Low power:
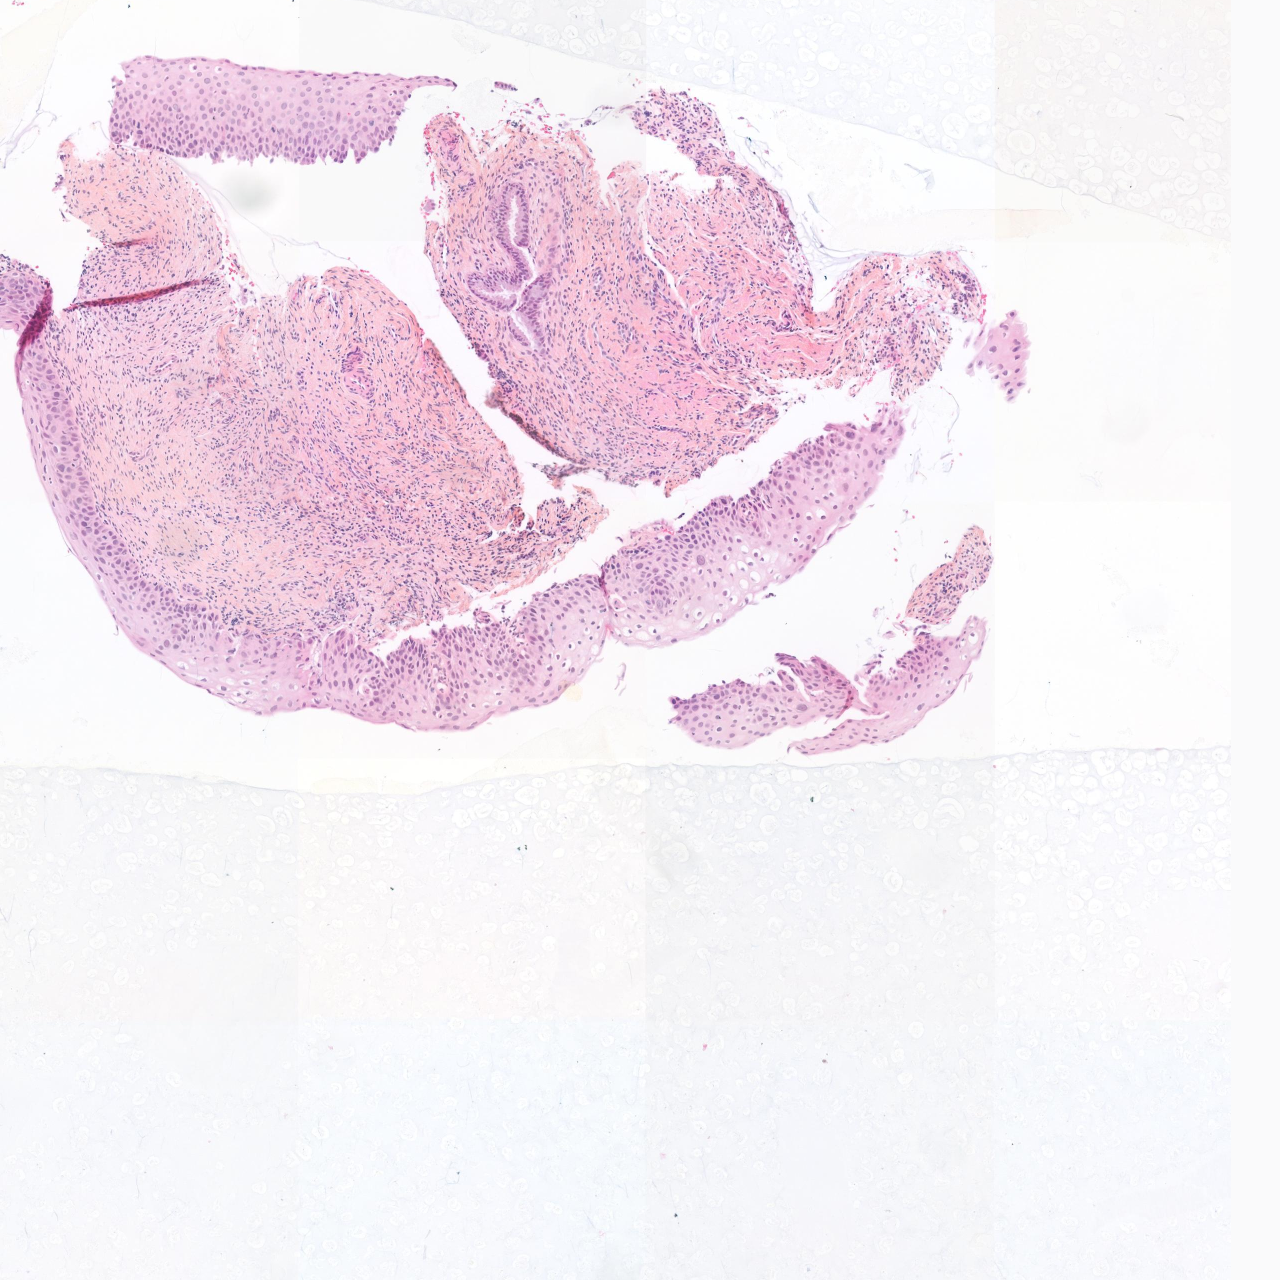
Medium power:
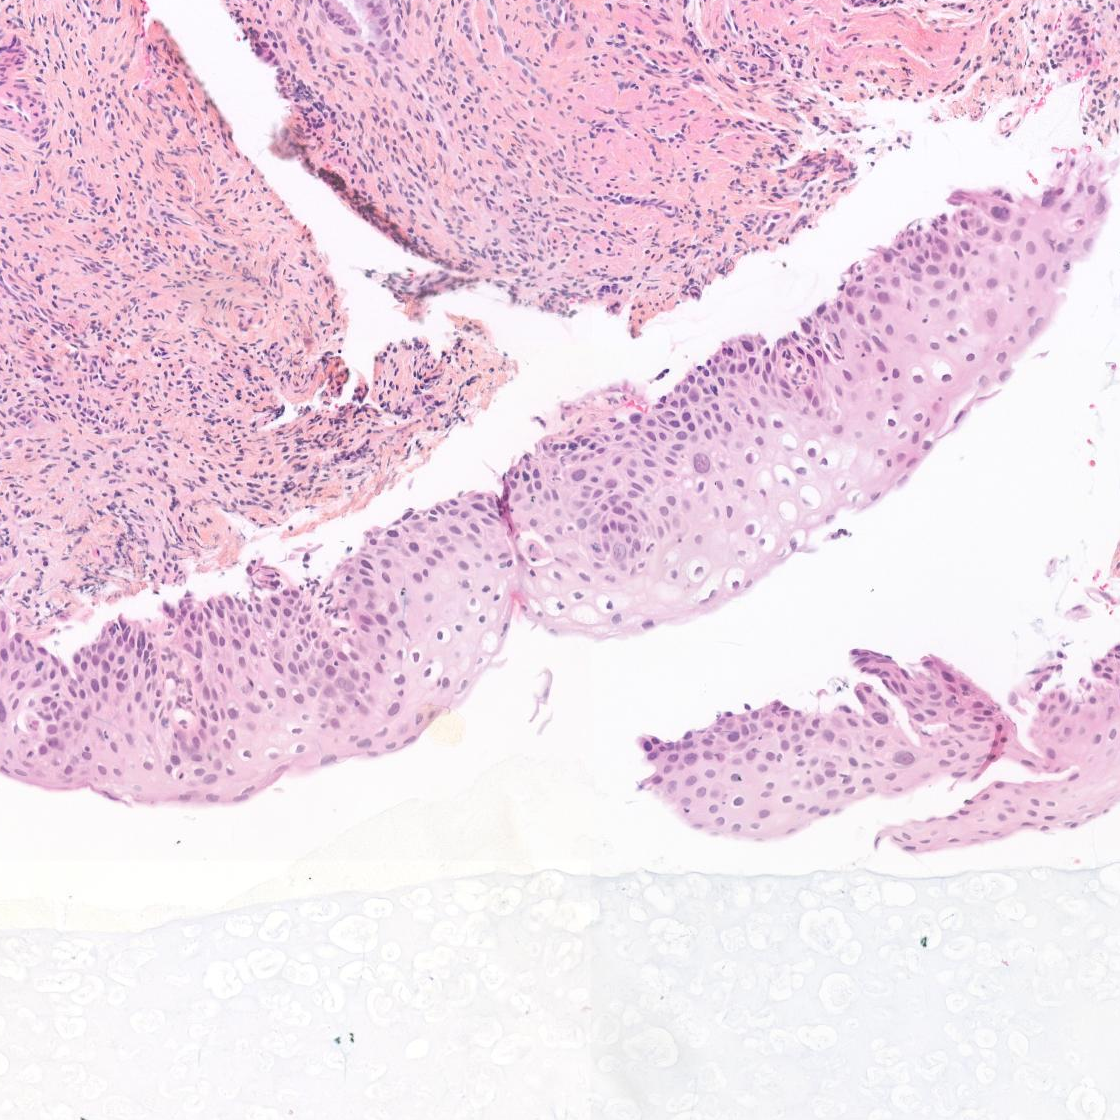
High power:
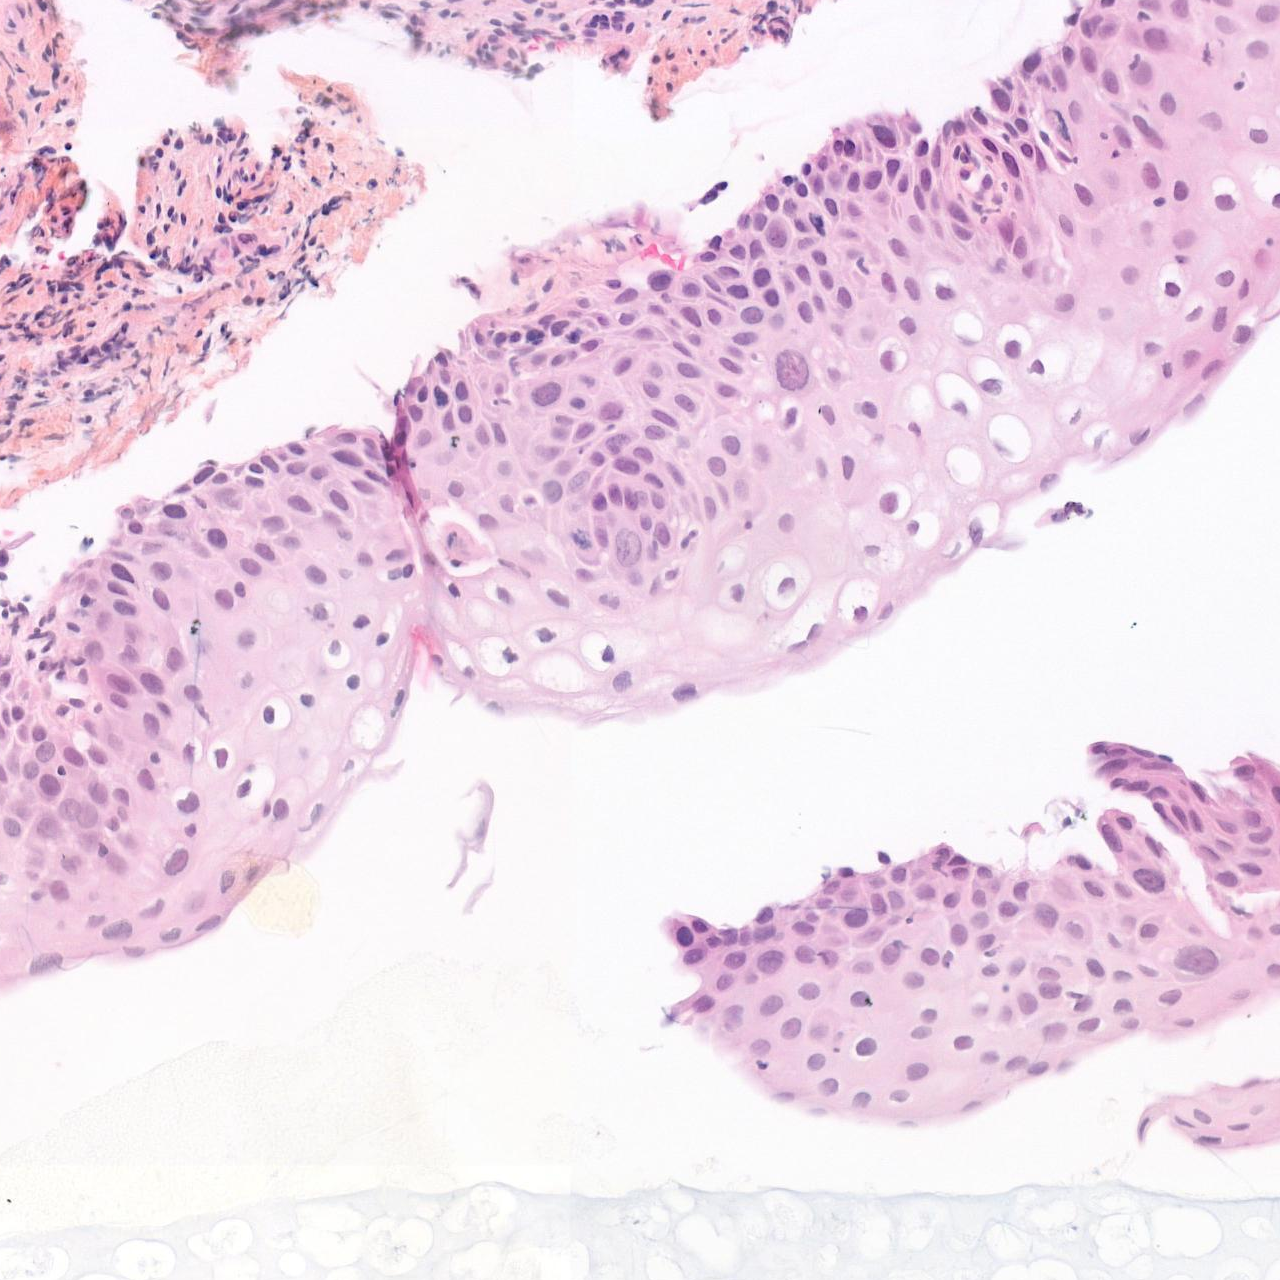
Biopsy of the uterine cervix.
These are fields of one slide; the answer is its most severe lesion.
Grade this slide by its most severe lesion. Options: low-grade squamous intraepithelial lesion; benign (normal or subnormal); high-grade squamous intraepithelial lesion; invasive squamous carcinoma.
Low-grade squamous intraepithelial lesion.